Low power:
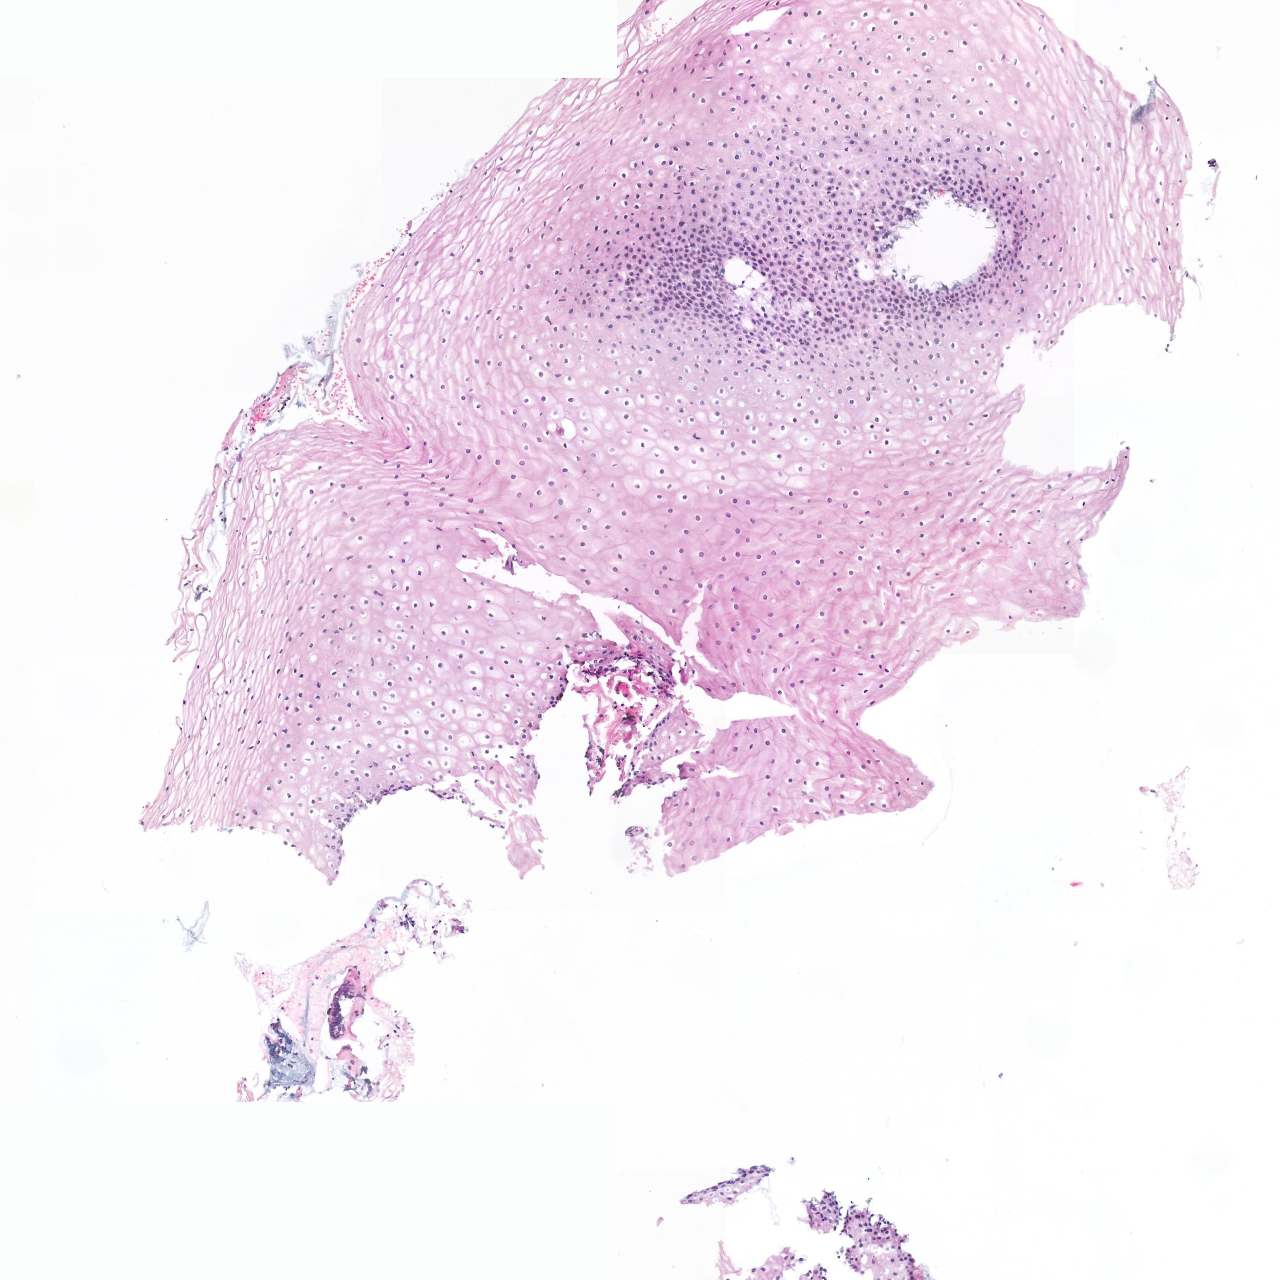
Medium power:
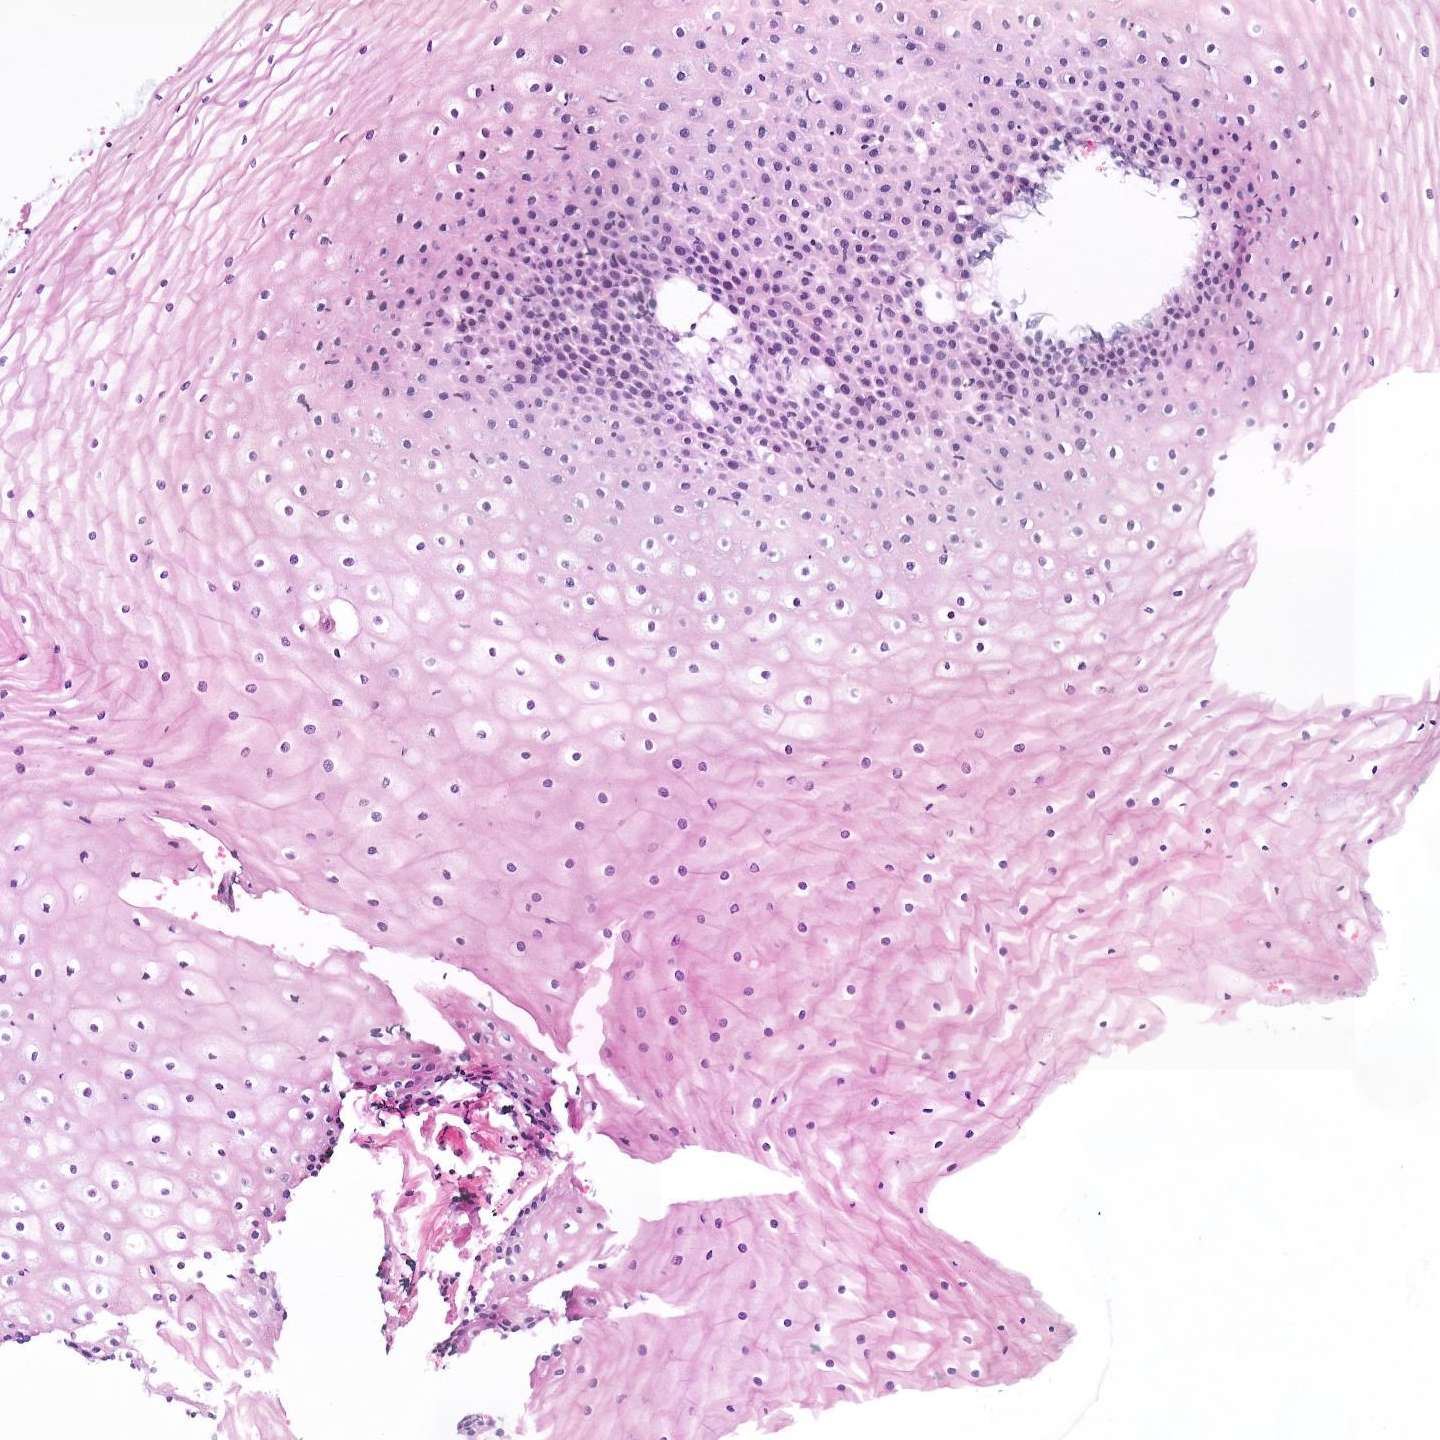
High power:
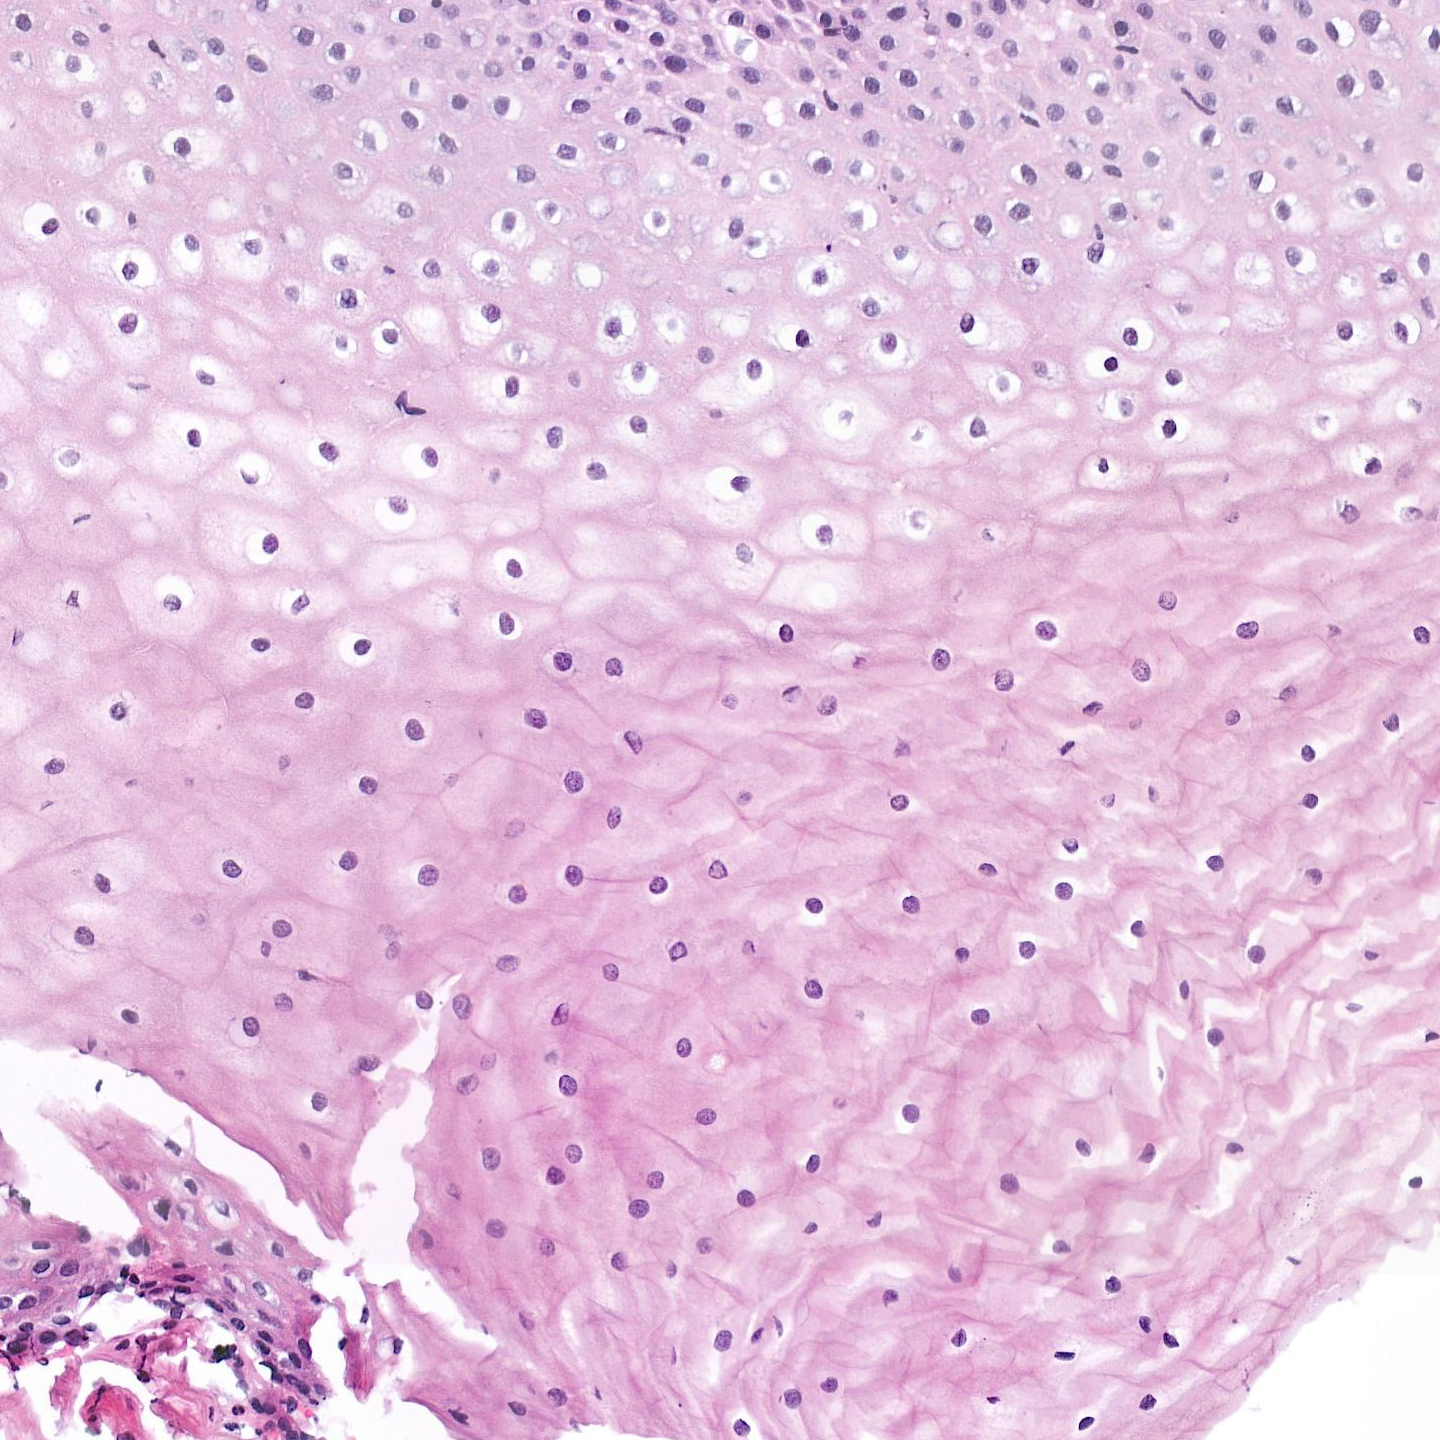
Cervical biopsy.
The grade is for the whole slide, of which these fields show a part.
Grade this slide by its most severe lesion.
Benign.